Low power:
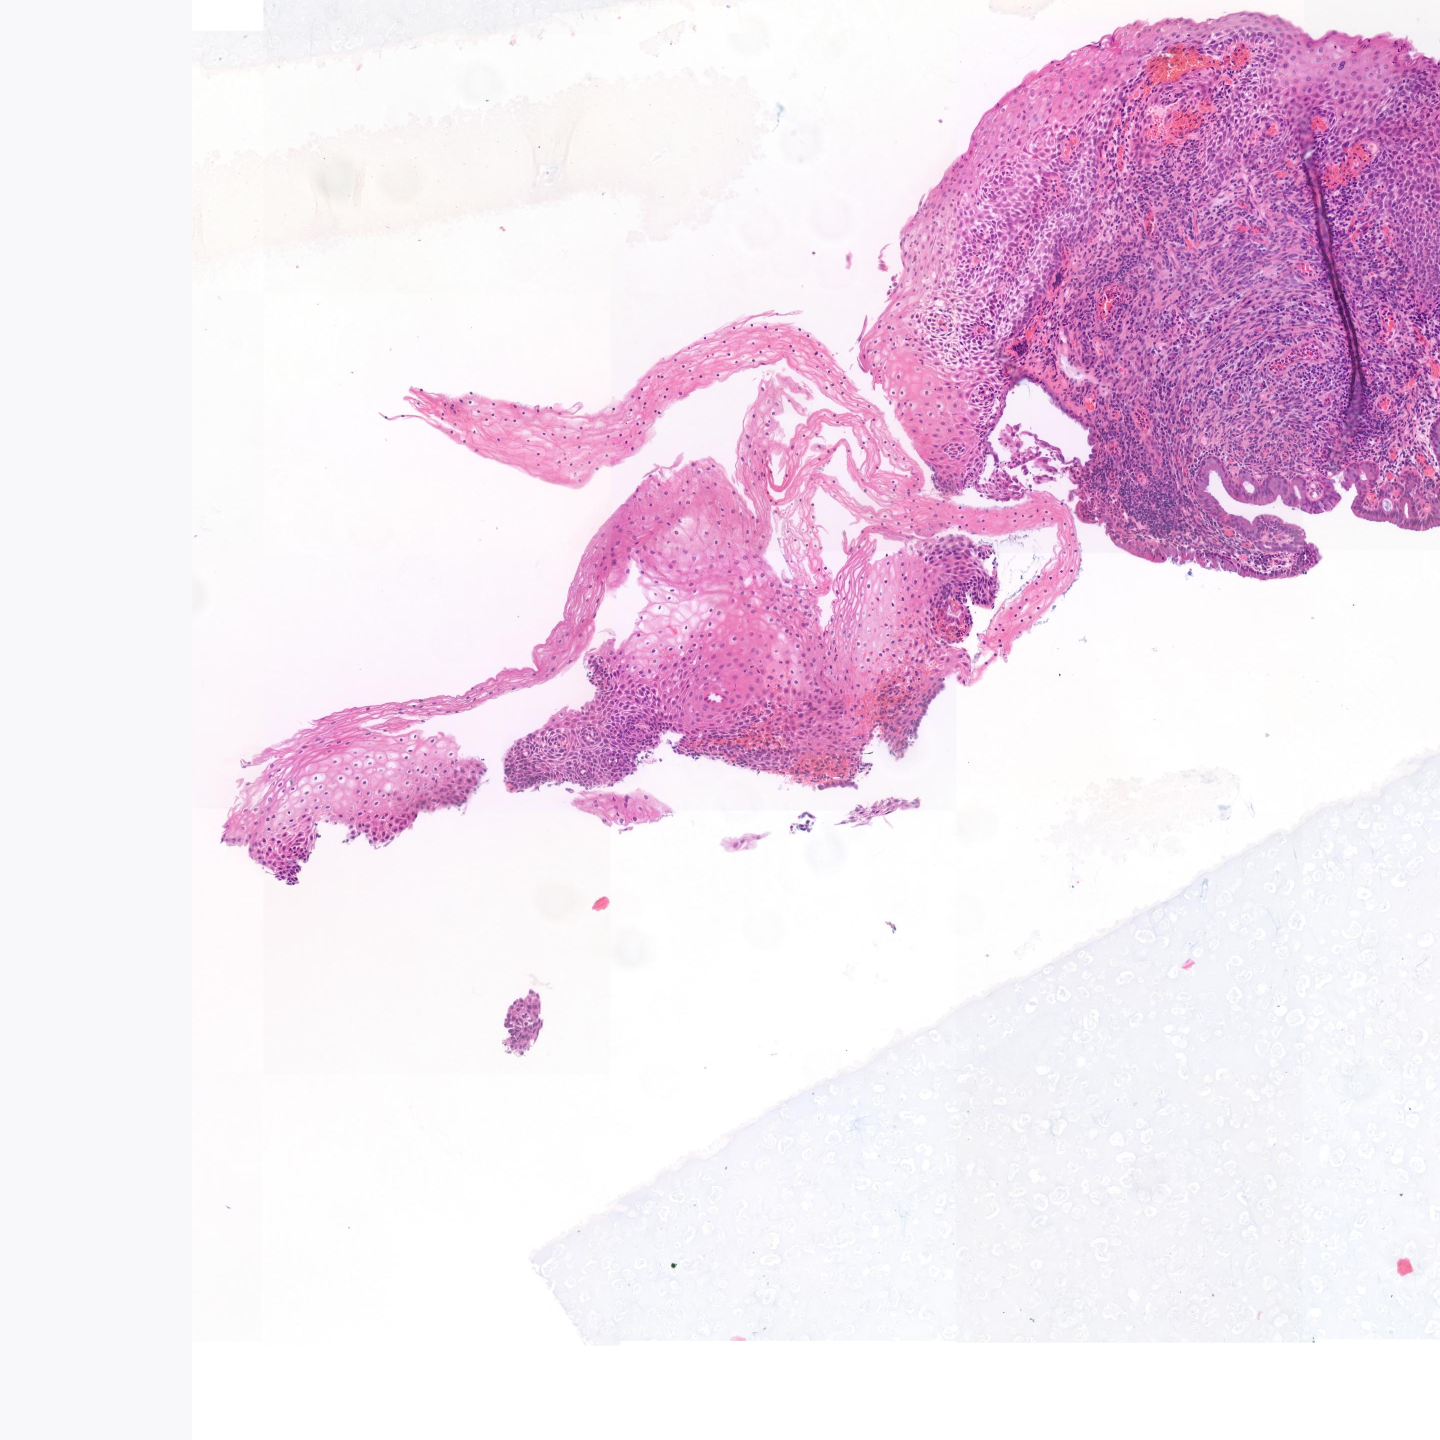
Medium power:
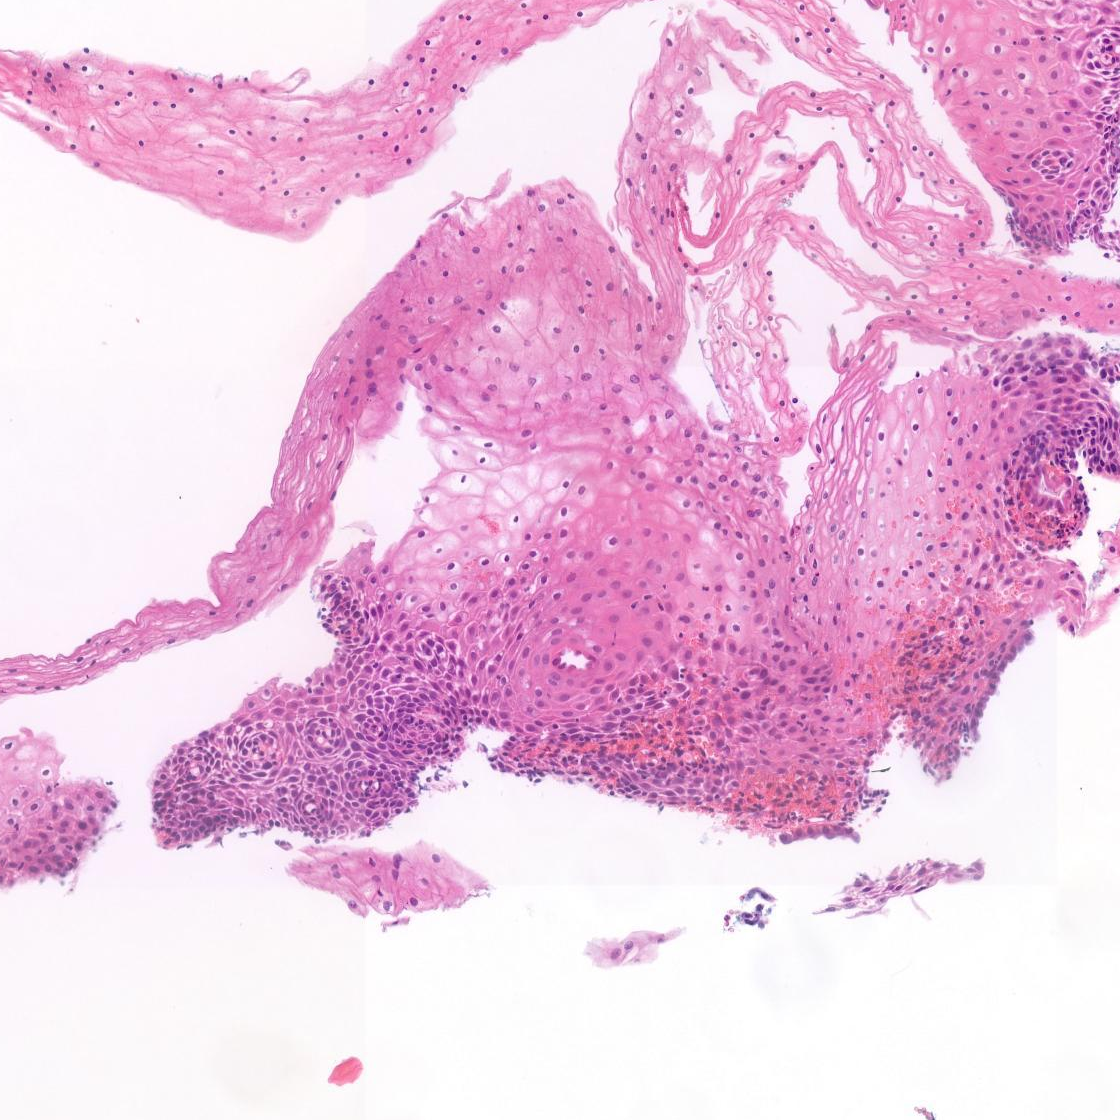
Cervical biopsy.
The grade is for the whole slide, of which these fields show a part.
Most severe finding on the slide: LSIL (low-grade squamous intraepithelial lesion).